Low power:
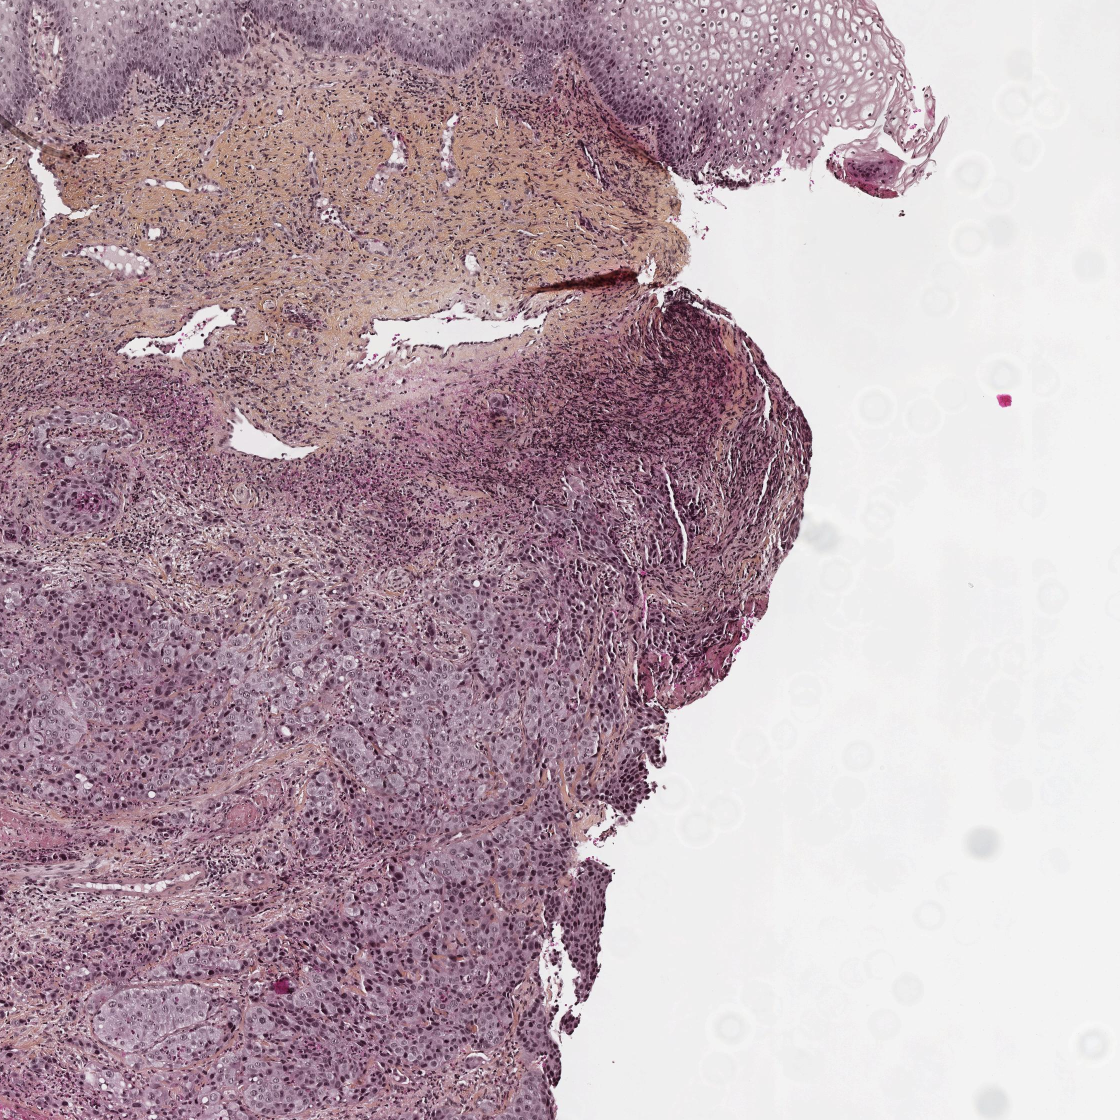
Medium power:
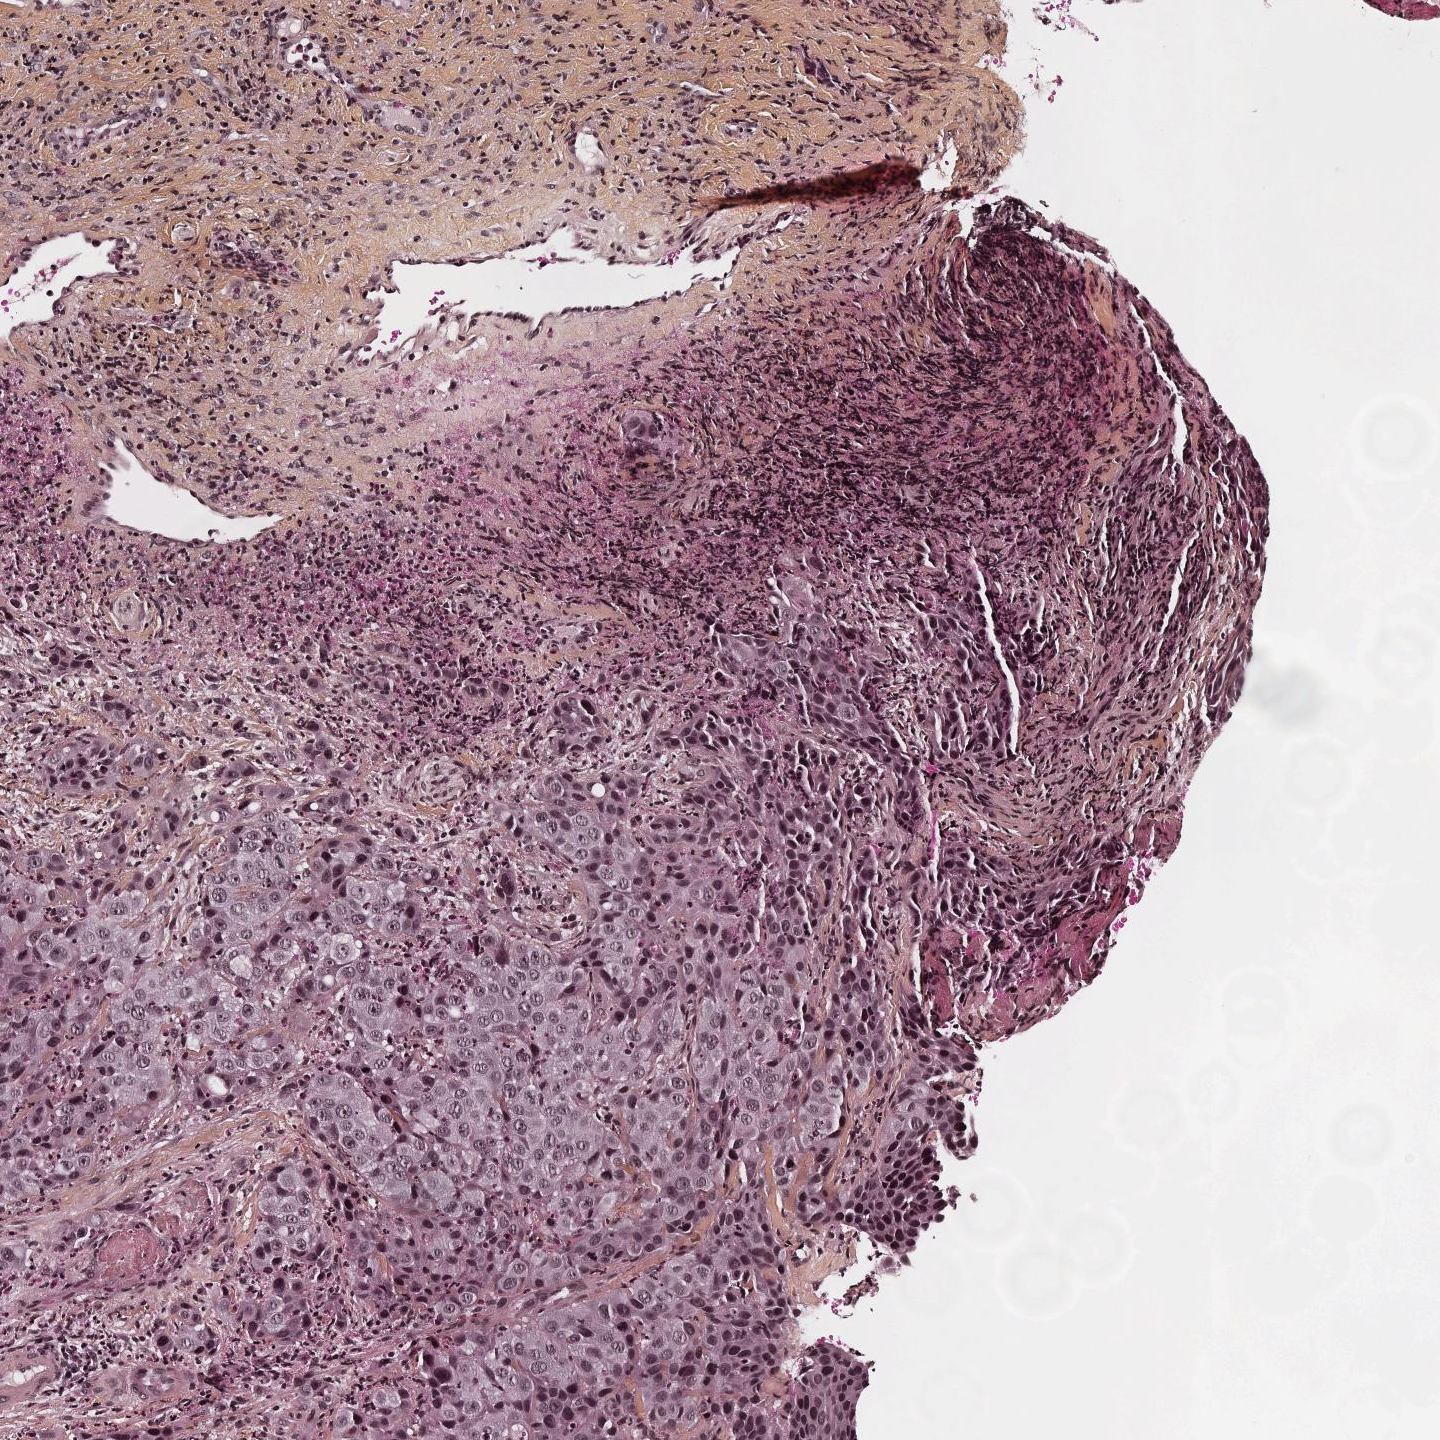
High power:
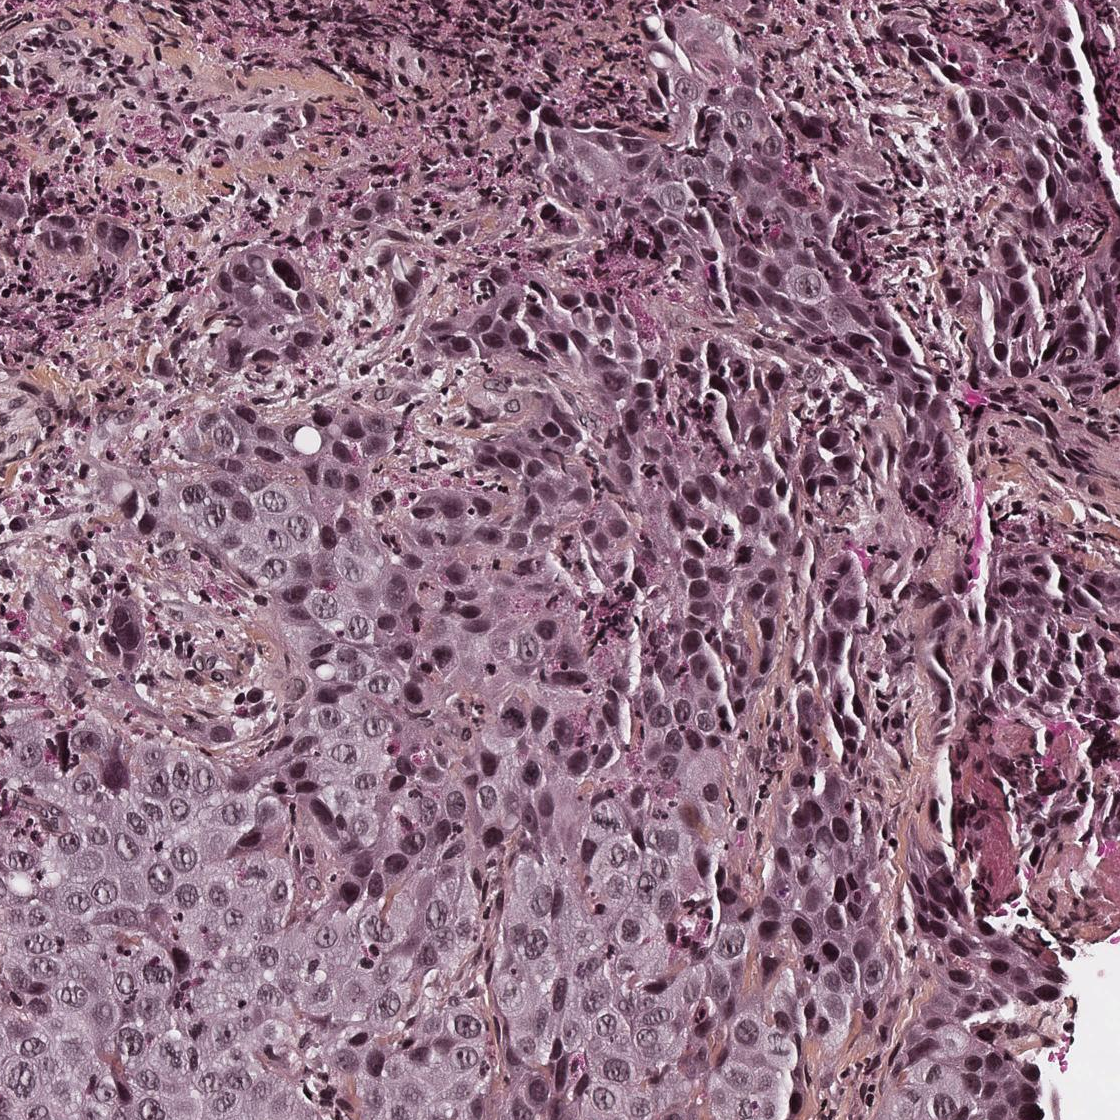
Biopsy of the uterine cervix.
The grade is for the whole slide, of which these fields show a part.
Most severe finding on the slide: invasive squamous carcinoma.